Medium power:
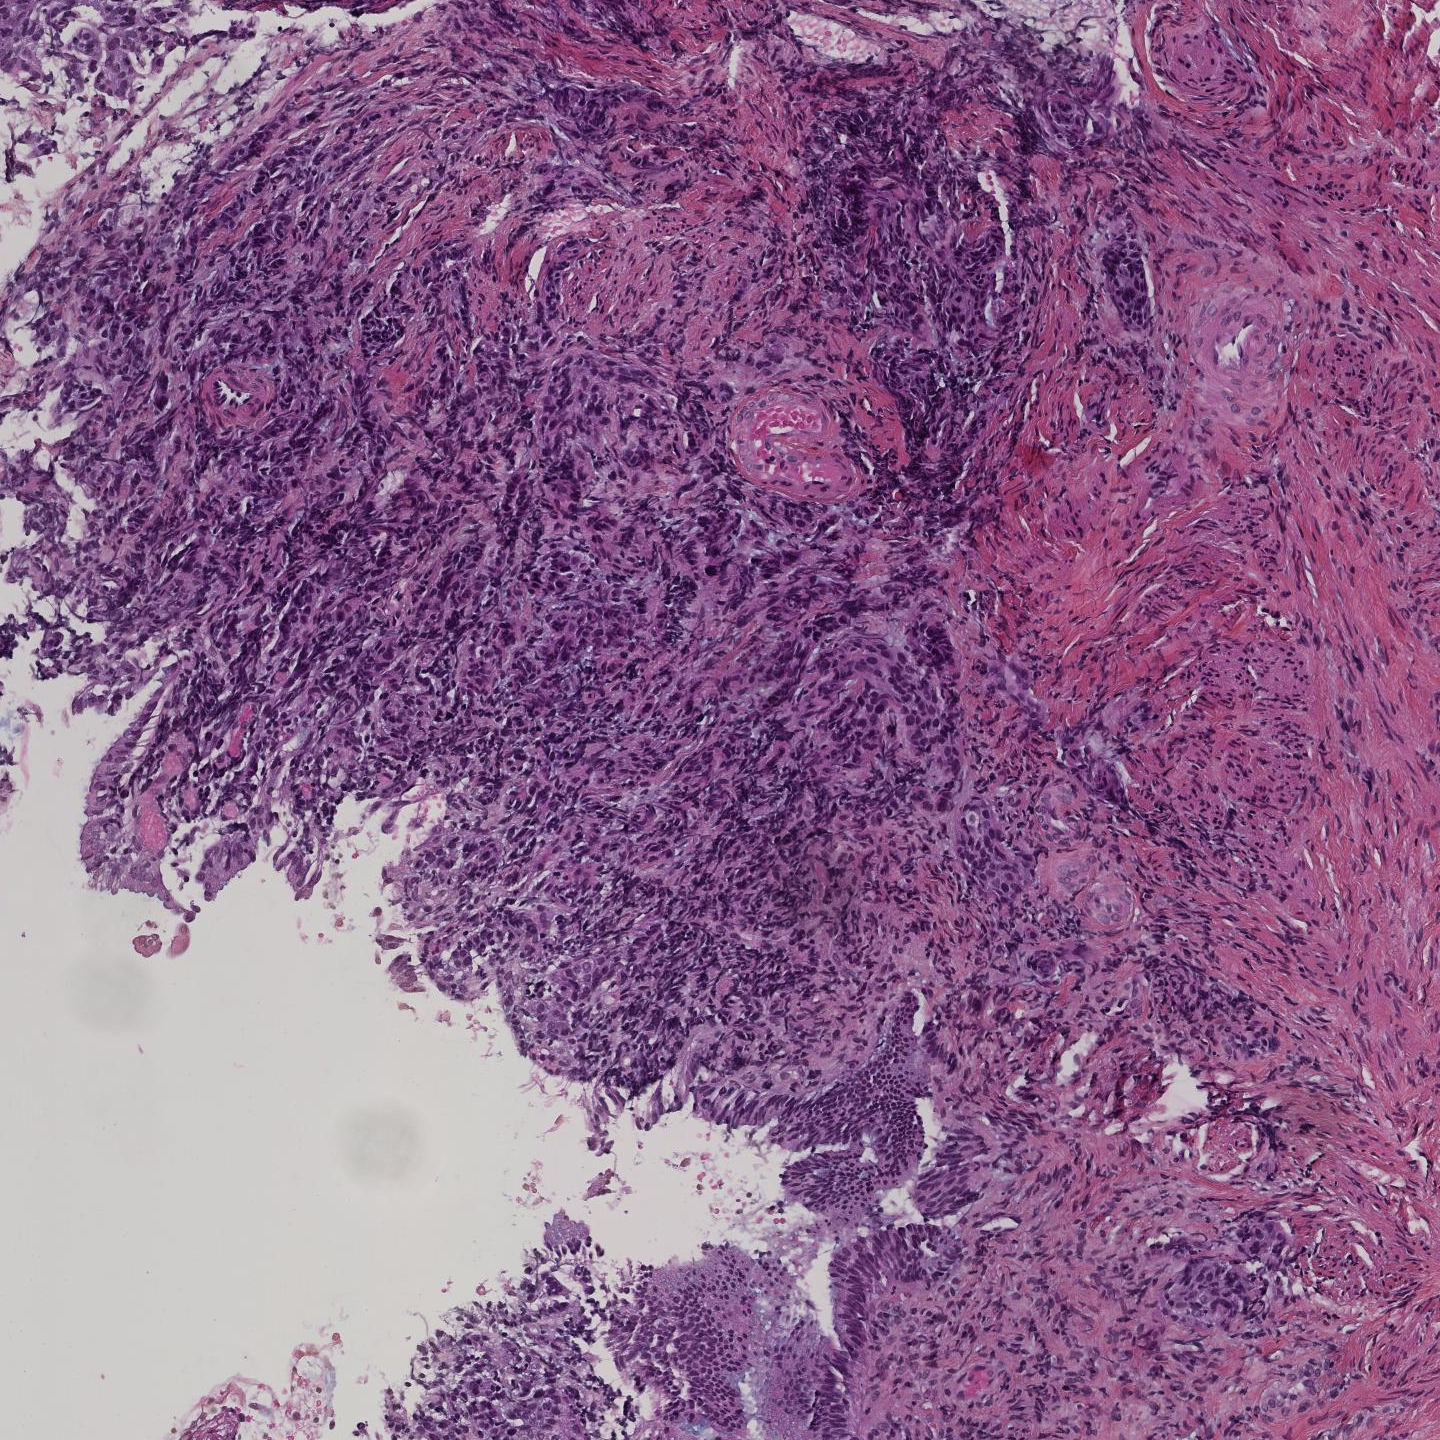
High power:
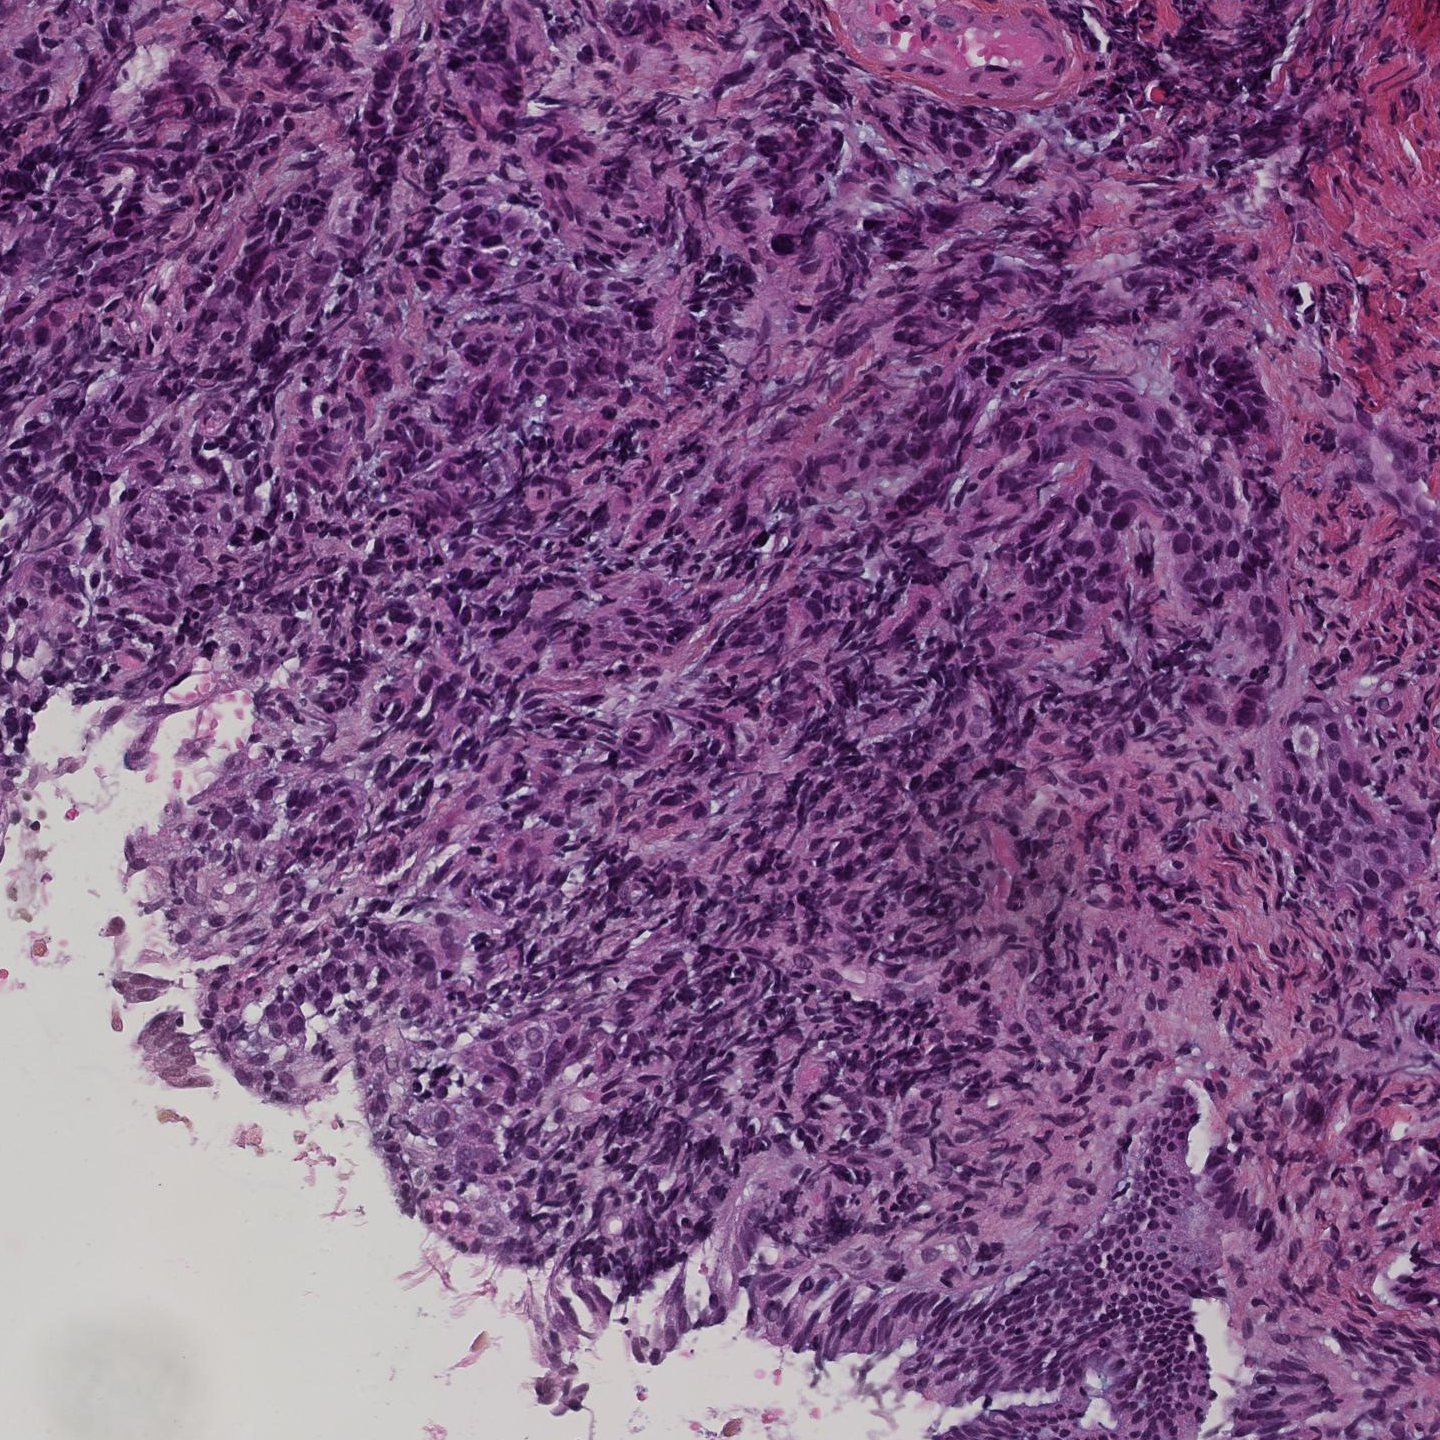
Cervical biopsy.
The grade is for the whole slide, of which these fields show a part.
Most severe finding on the slide: invasive cancer (squamous carcinoma).